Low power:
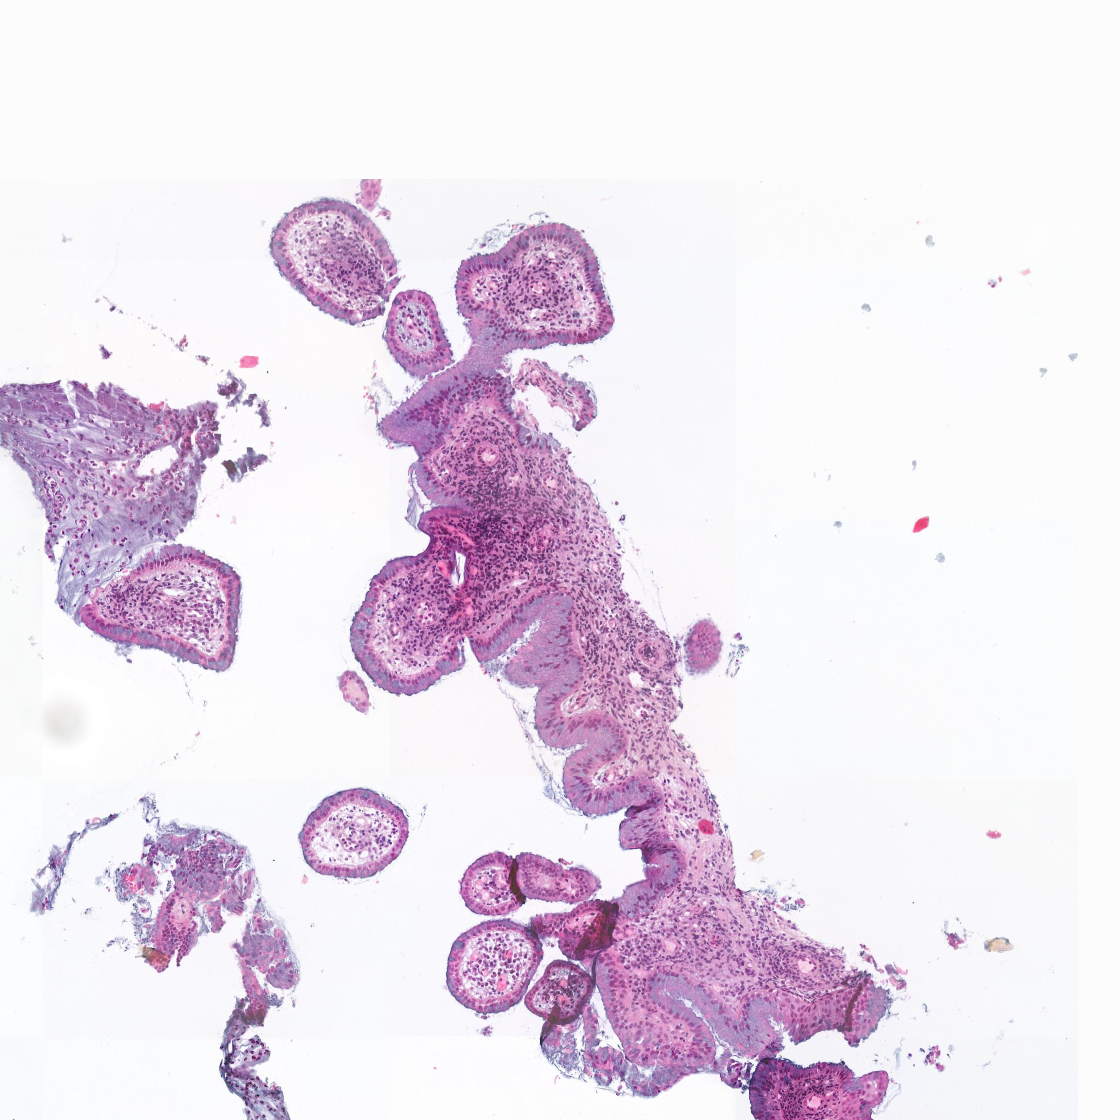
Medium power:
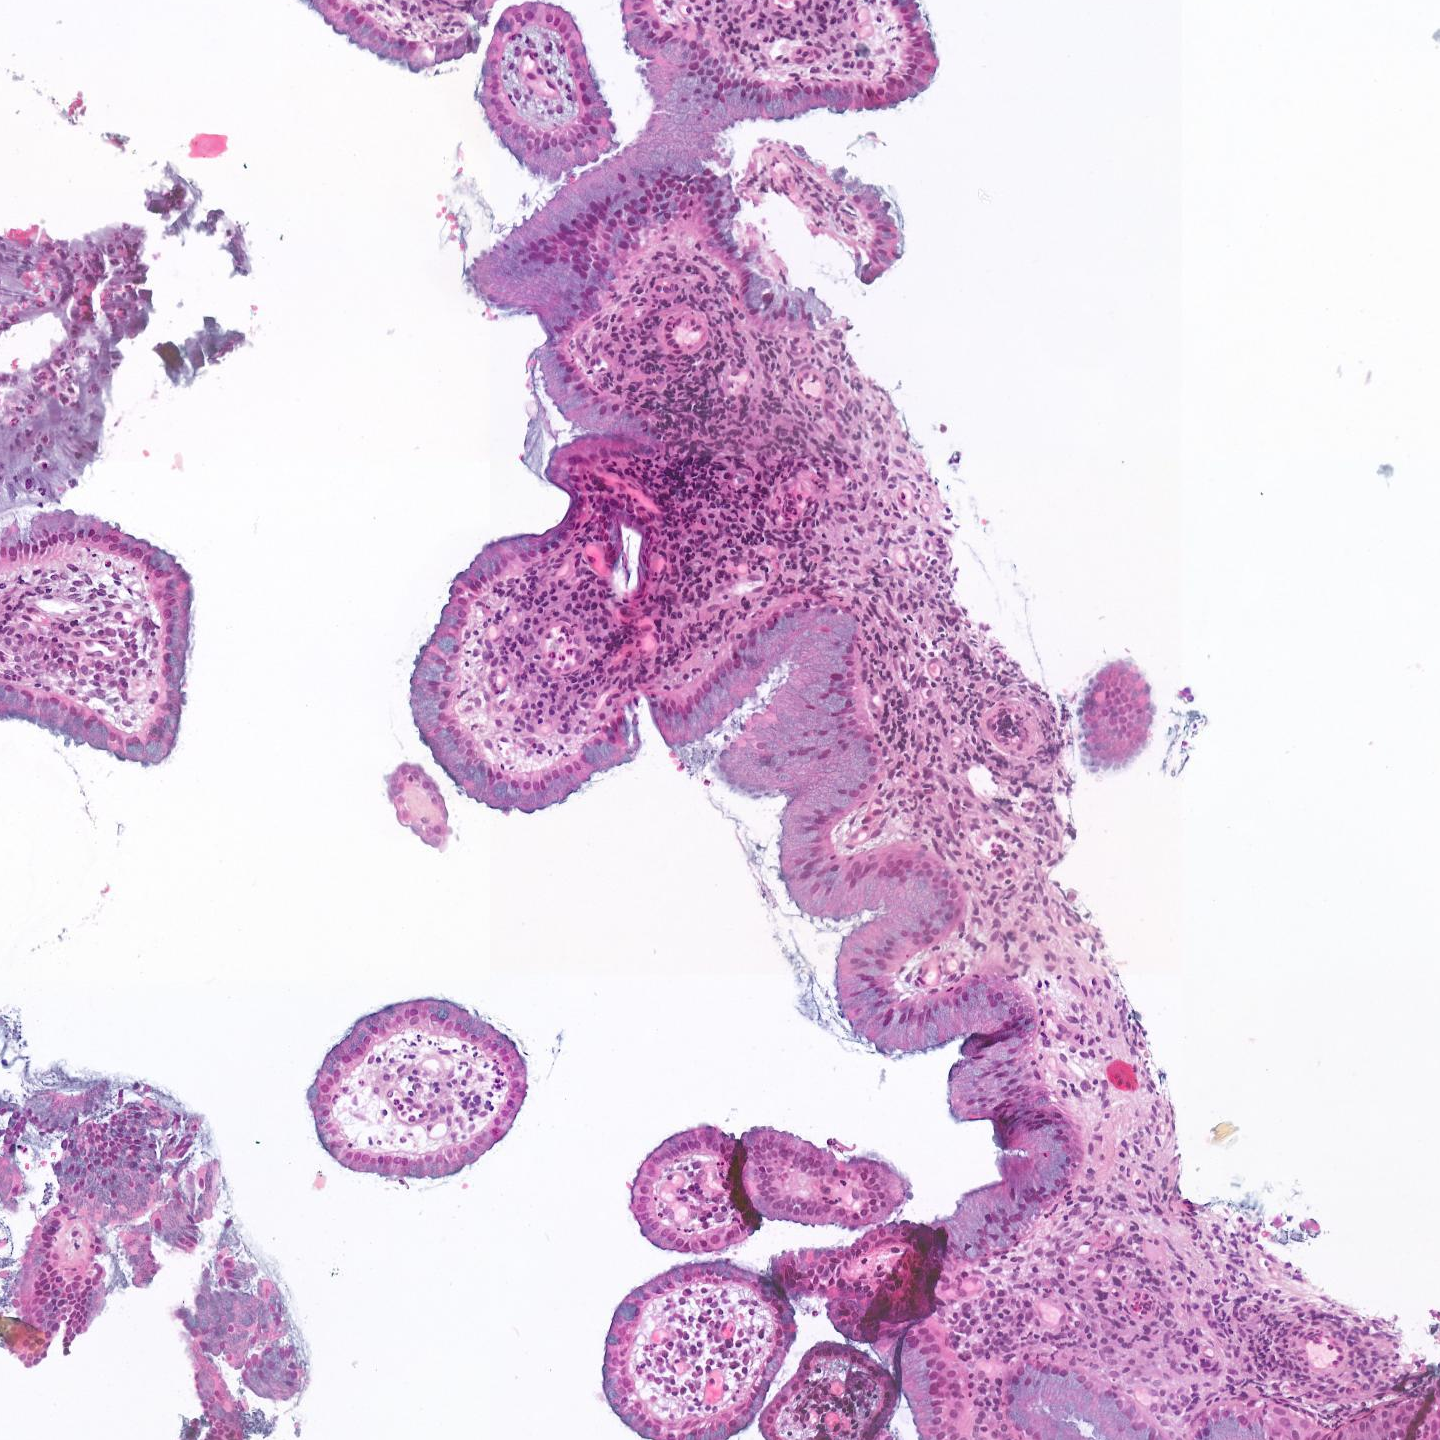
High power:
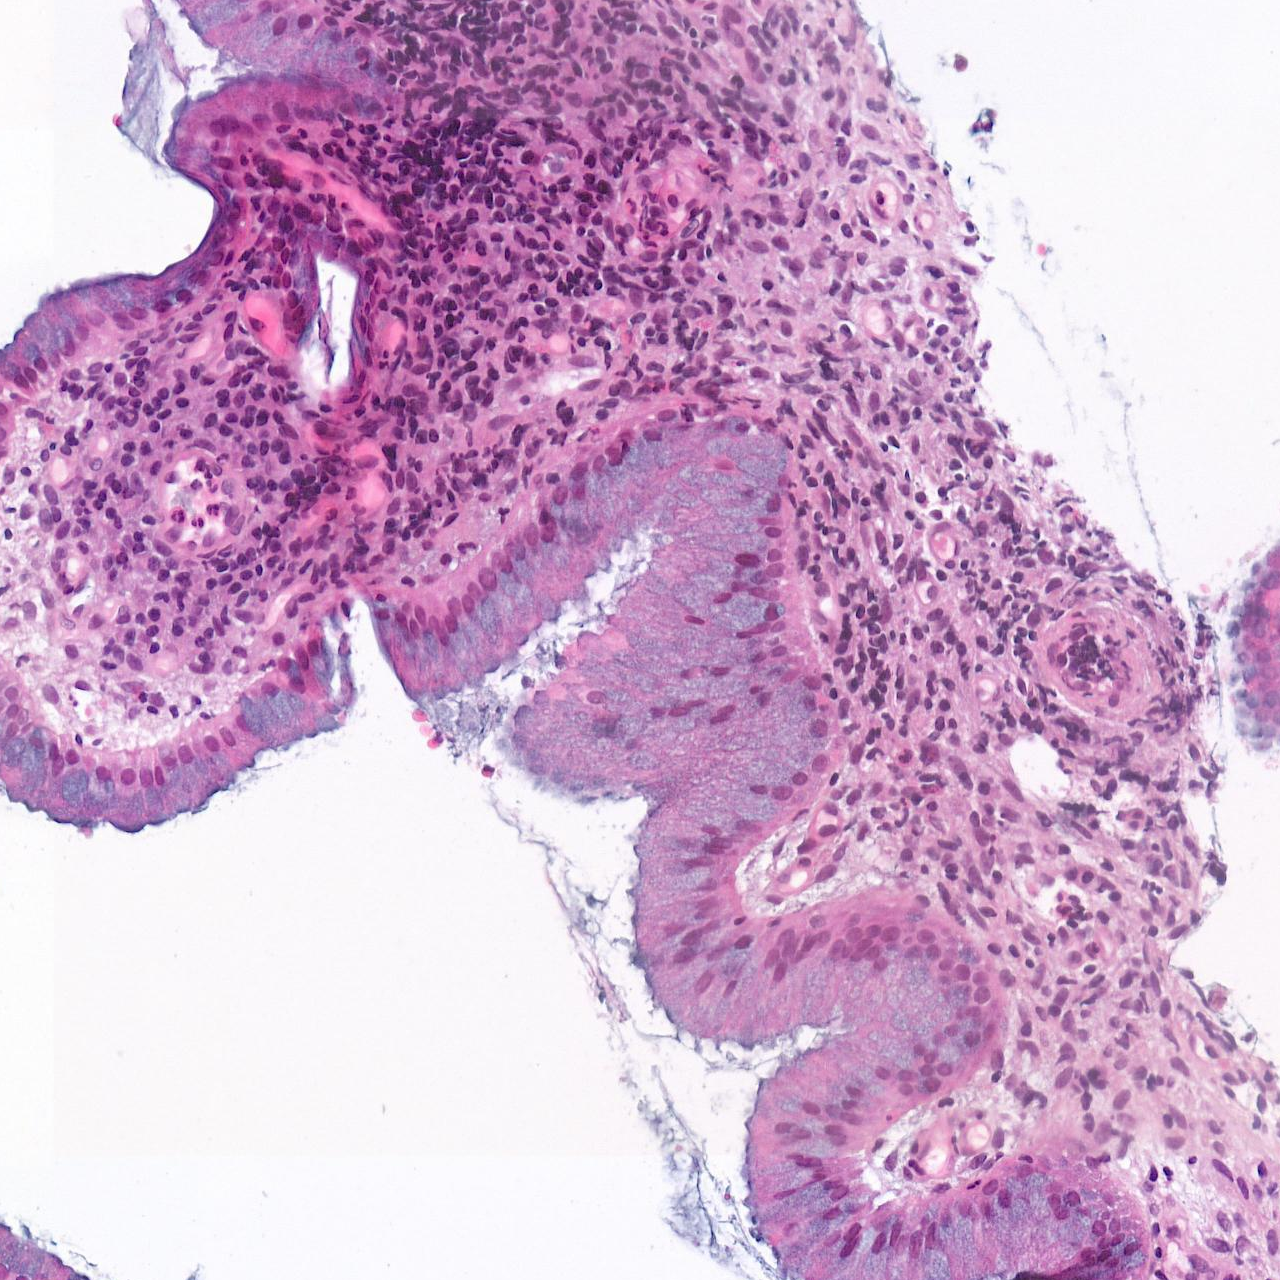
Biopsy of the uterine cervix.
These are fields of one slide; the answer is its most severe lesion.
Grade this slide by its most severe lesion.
Most severe finding on the slide: benign (normal or subnormal).